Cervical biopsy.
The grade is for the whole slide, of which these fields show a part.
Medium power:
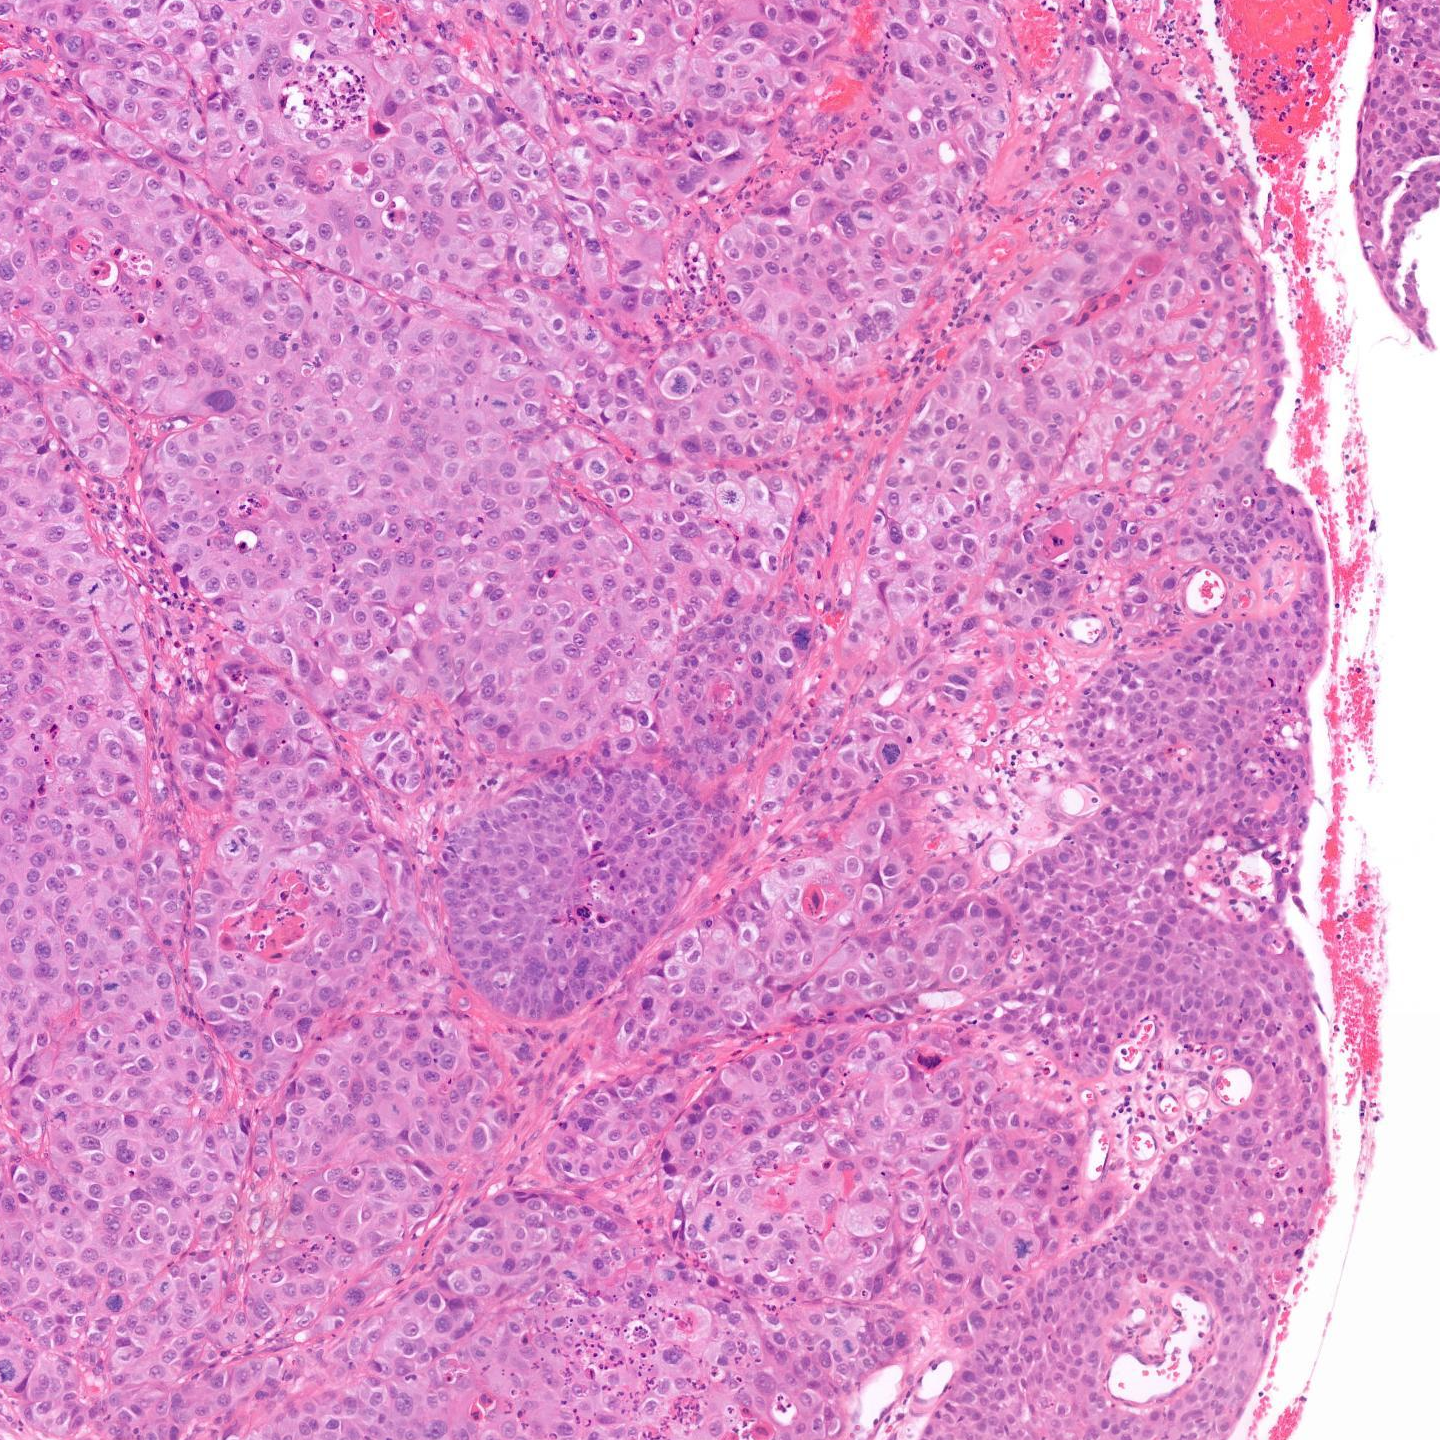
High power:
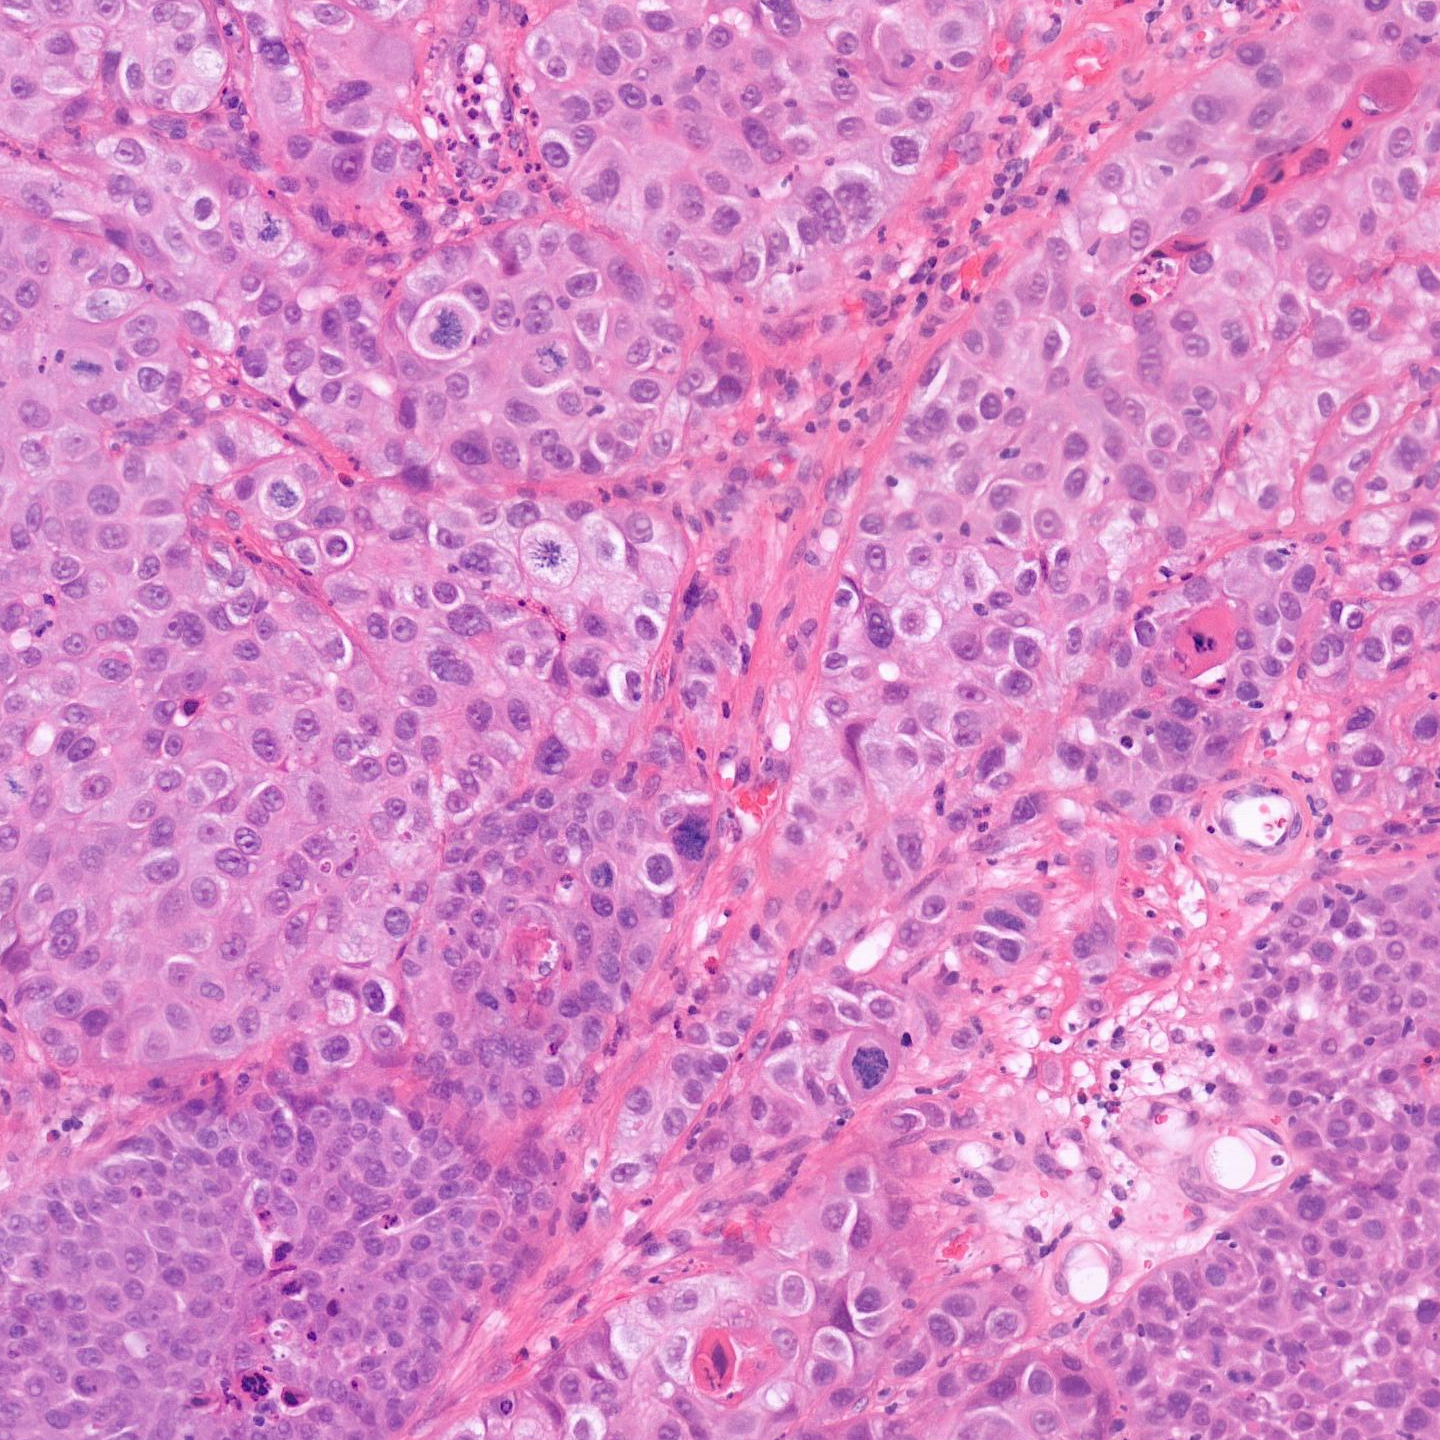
Slide grade: invasive squamous carcinoma.